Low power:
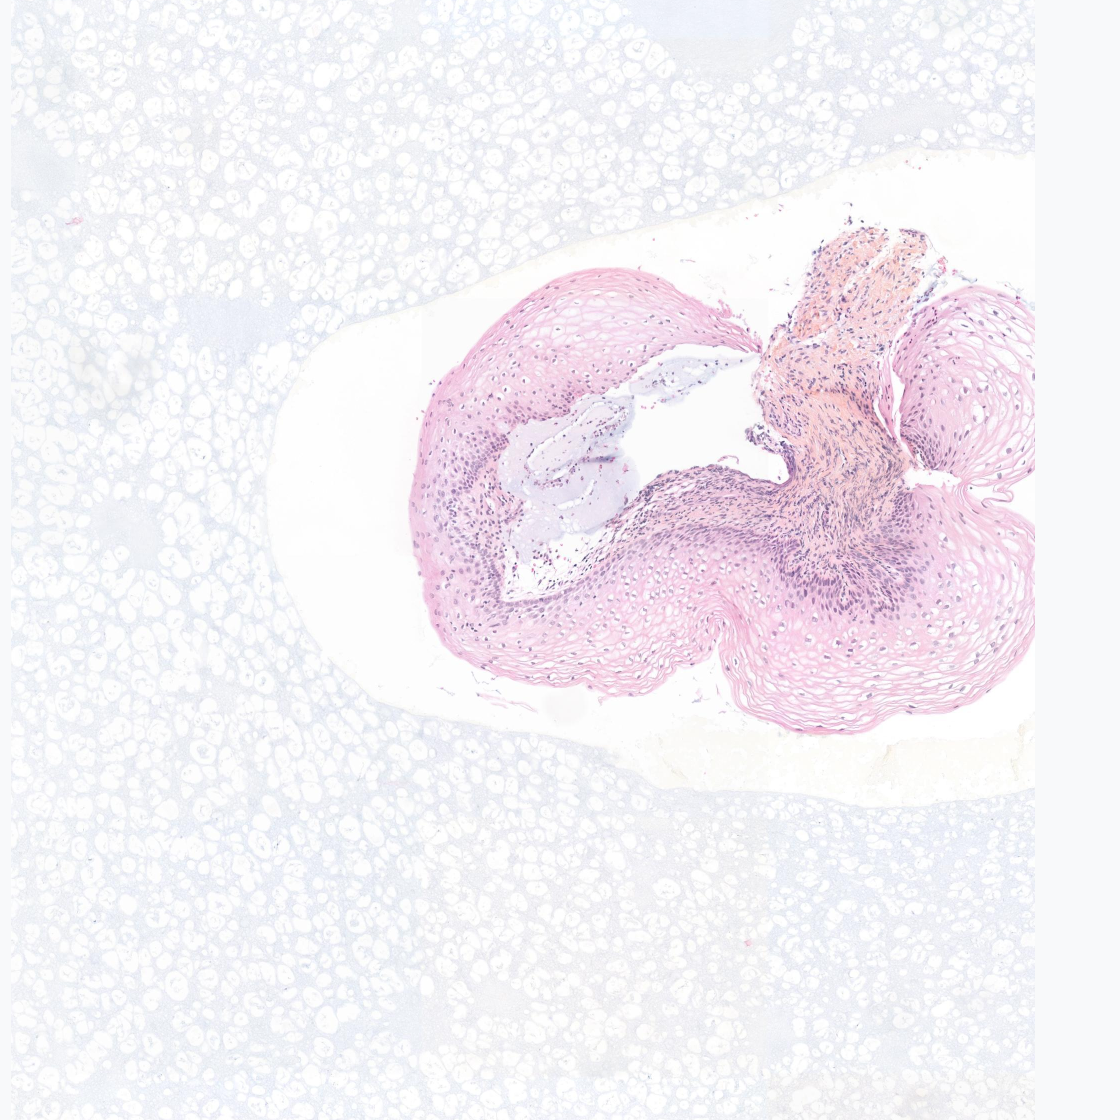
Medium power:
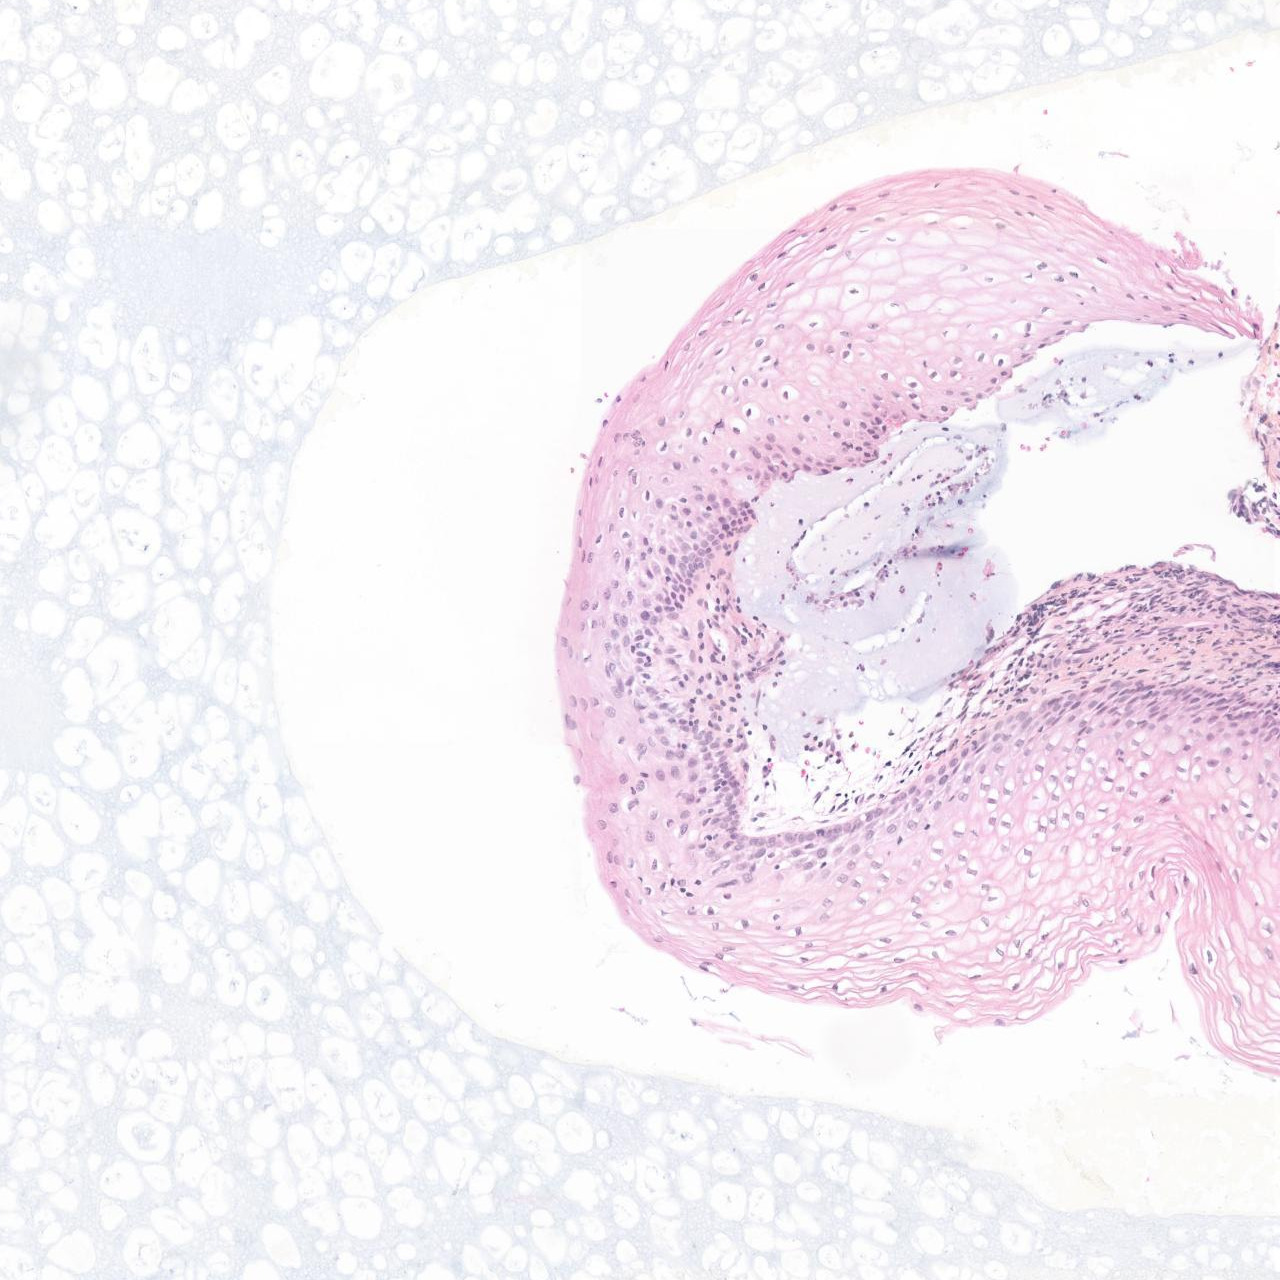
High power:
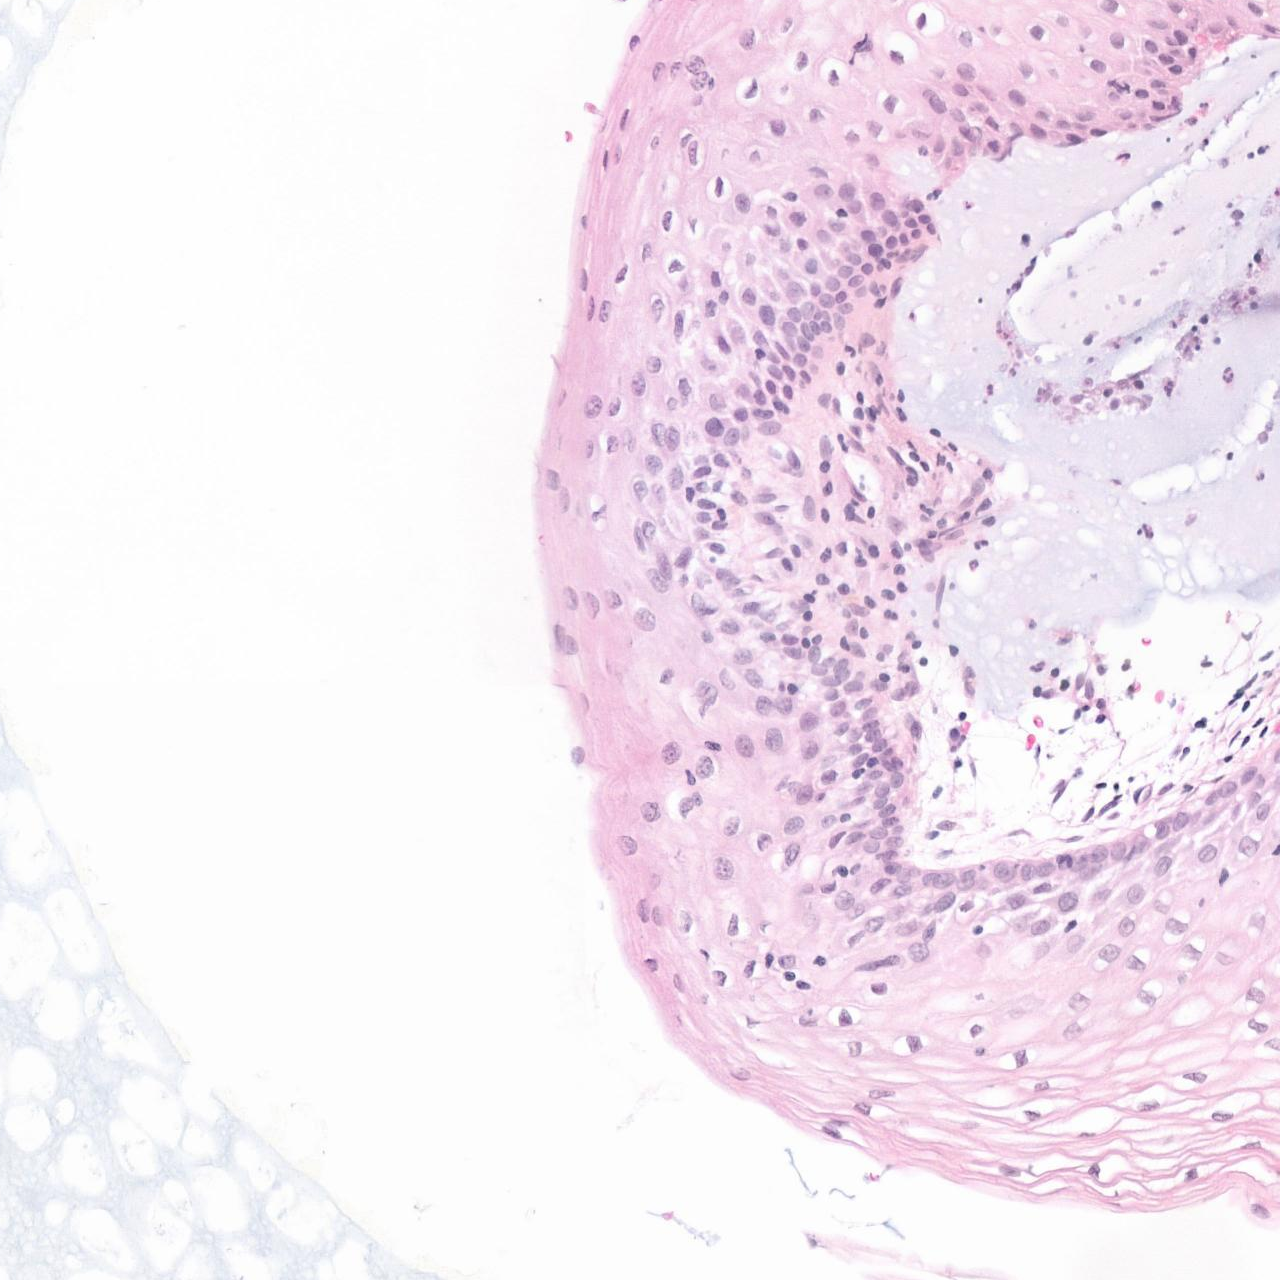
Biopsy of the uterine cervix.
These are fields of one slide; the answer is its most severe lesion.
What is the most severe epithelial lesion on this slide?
Most severe finding on the slide: benign.